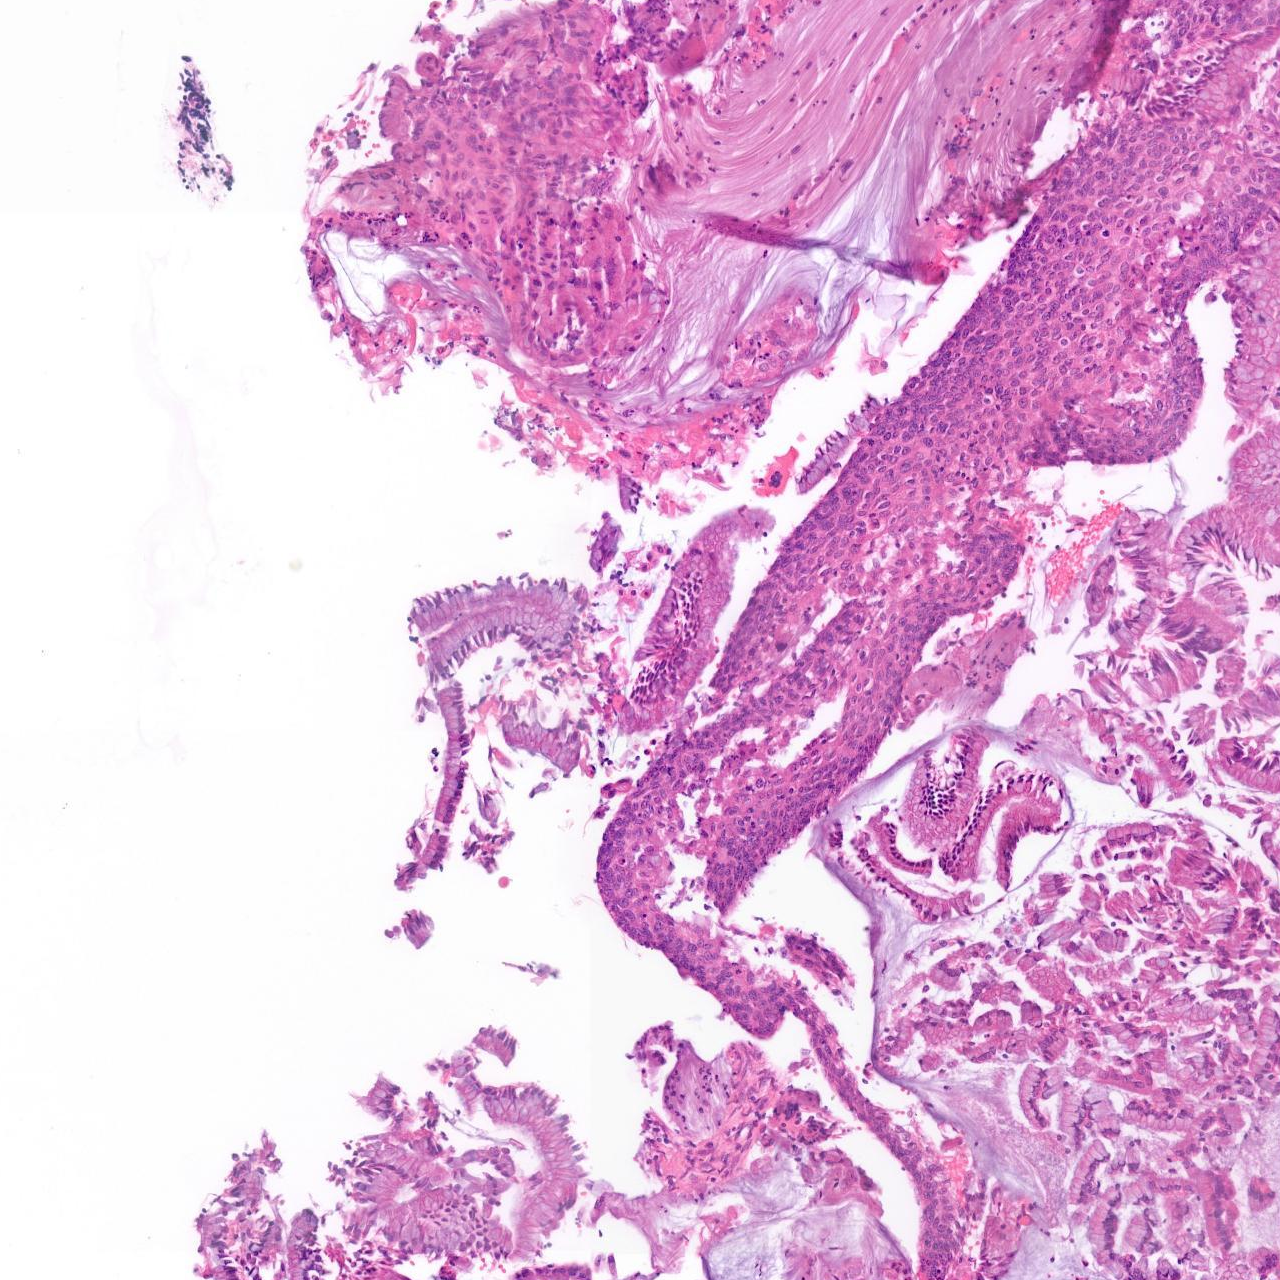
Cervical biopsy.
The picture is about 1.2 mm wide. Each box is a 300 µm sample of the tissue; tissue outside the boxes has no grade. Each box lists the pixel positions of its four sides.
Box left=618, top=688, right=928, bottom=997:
Low-grade squamous intraepithelial lesion.
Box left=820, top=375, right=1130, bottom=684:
Low-grade squamous intraepithelial lesion.